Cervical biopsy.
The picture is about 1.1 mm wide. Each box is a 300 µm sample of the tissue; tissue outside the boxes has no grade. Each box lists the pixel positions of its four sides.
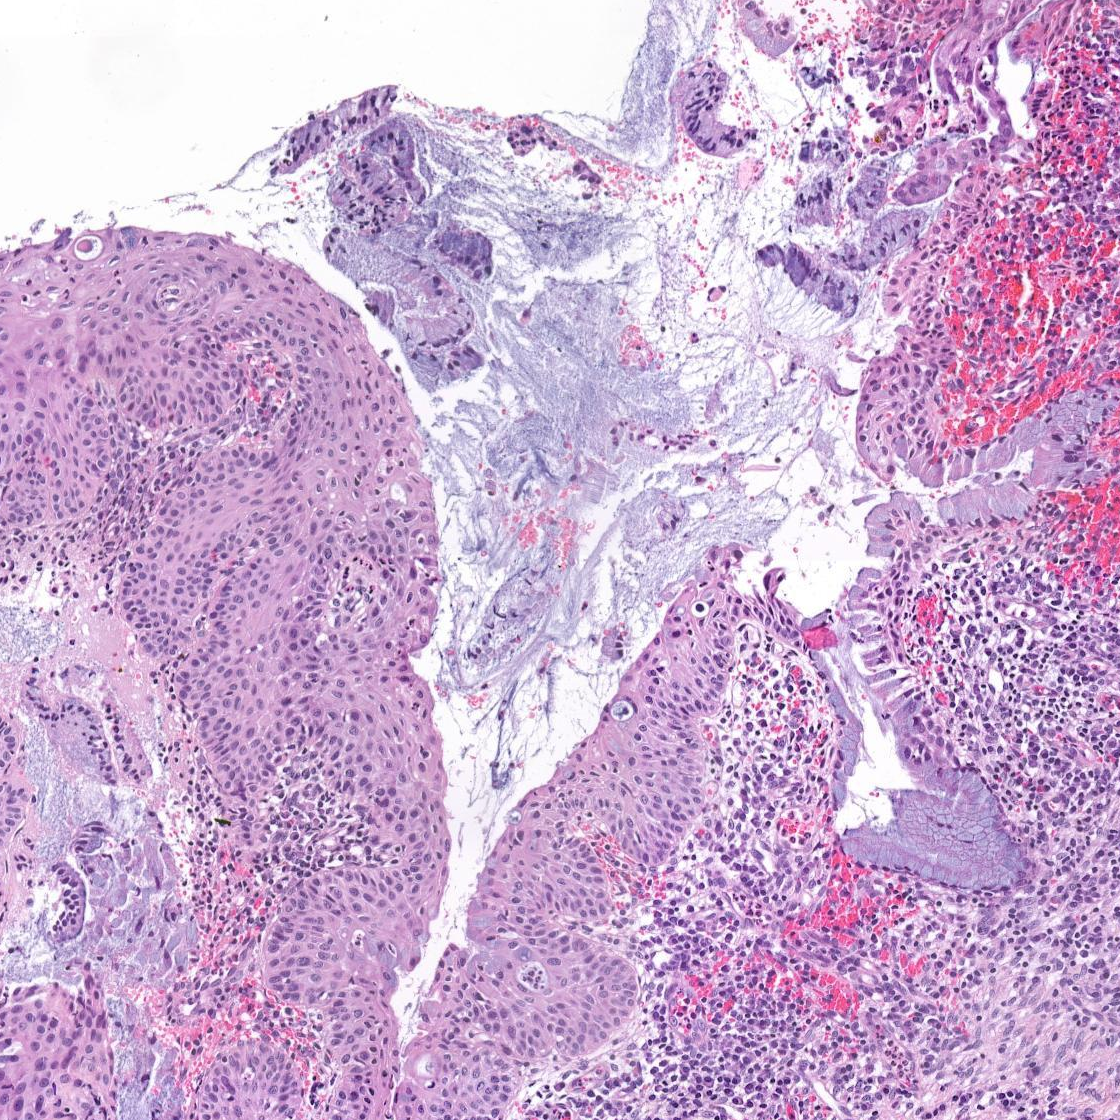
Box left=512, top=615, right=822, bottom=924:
Benign (normal or subnormal).